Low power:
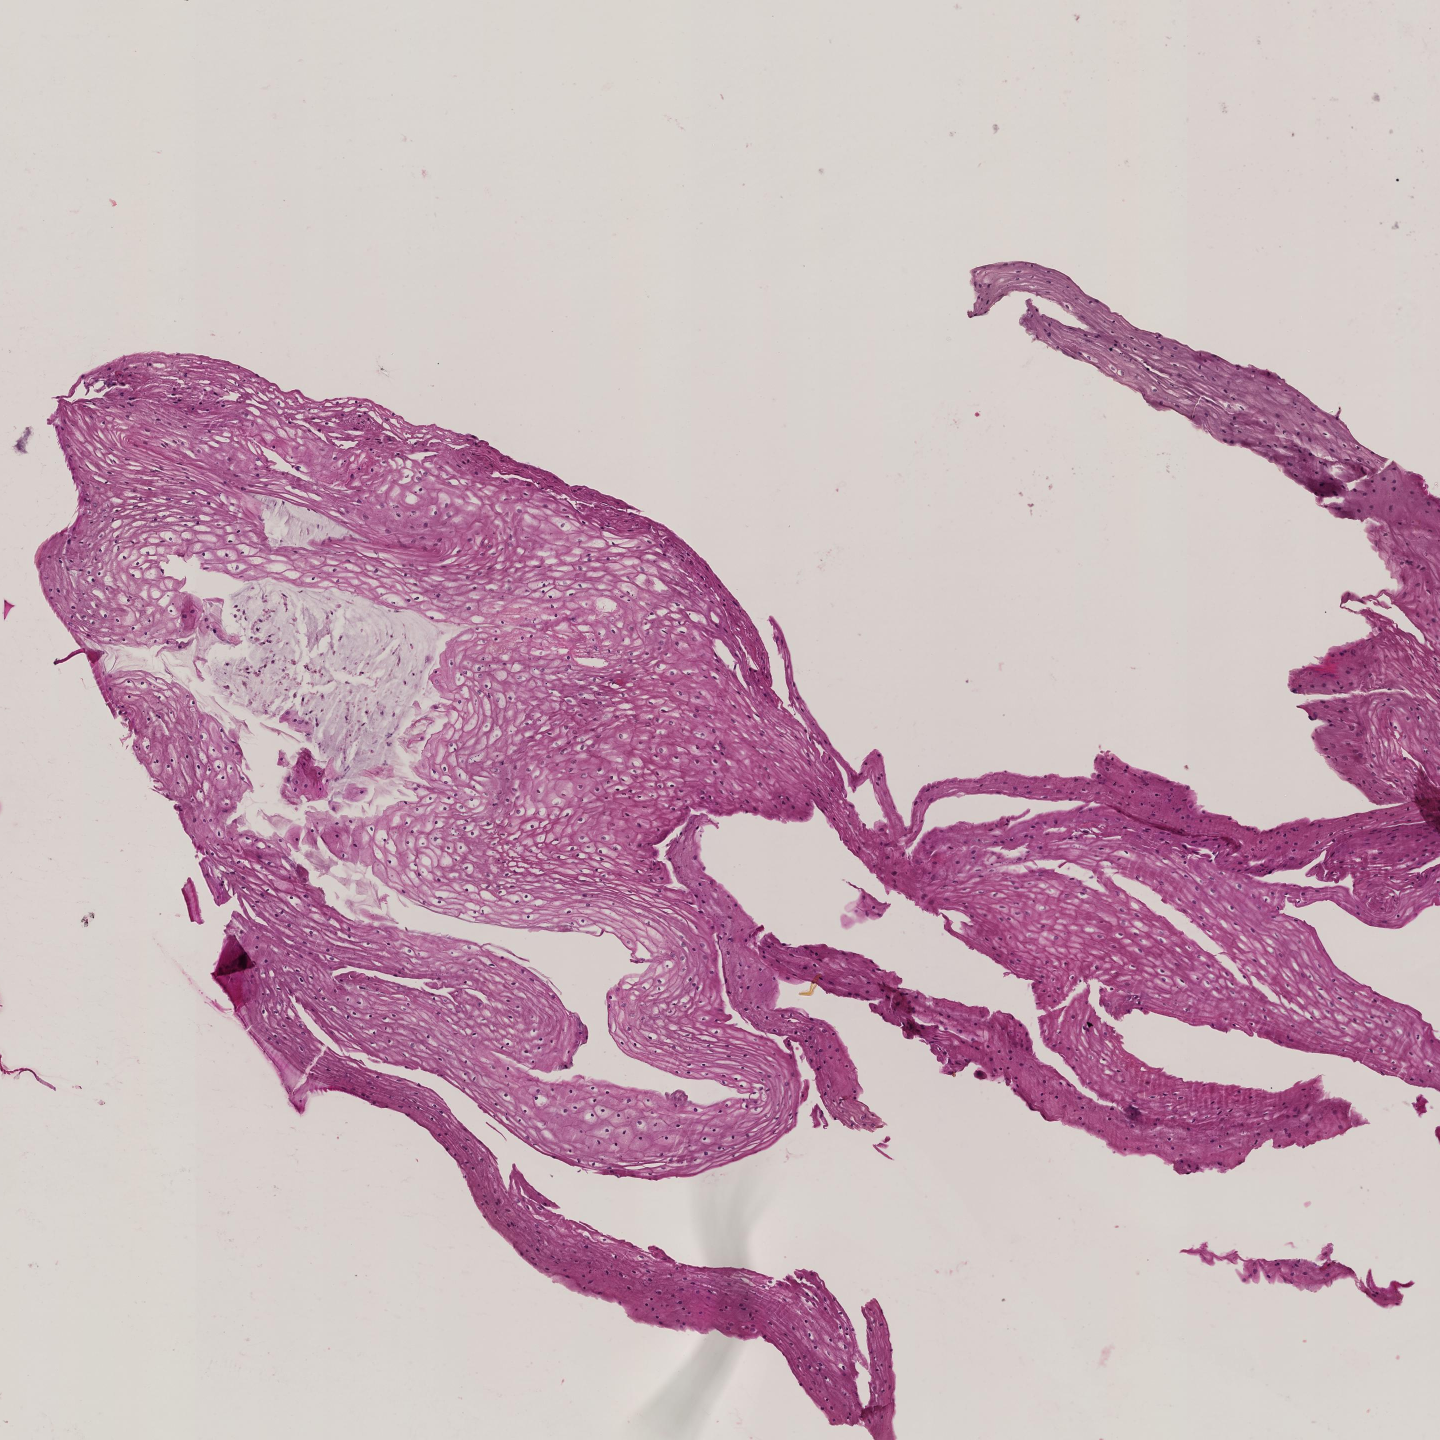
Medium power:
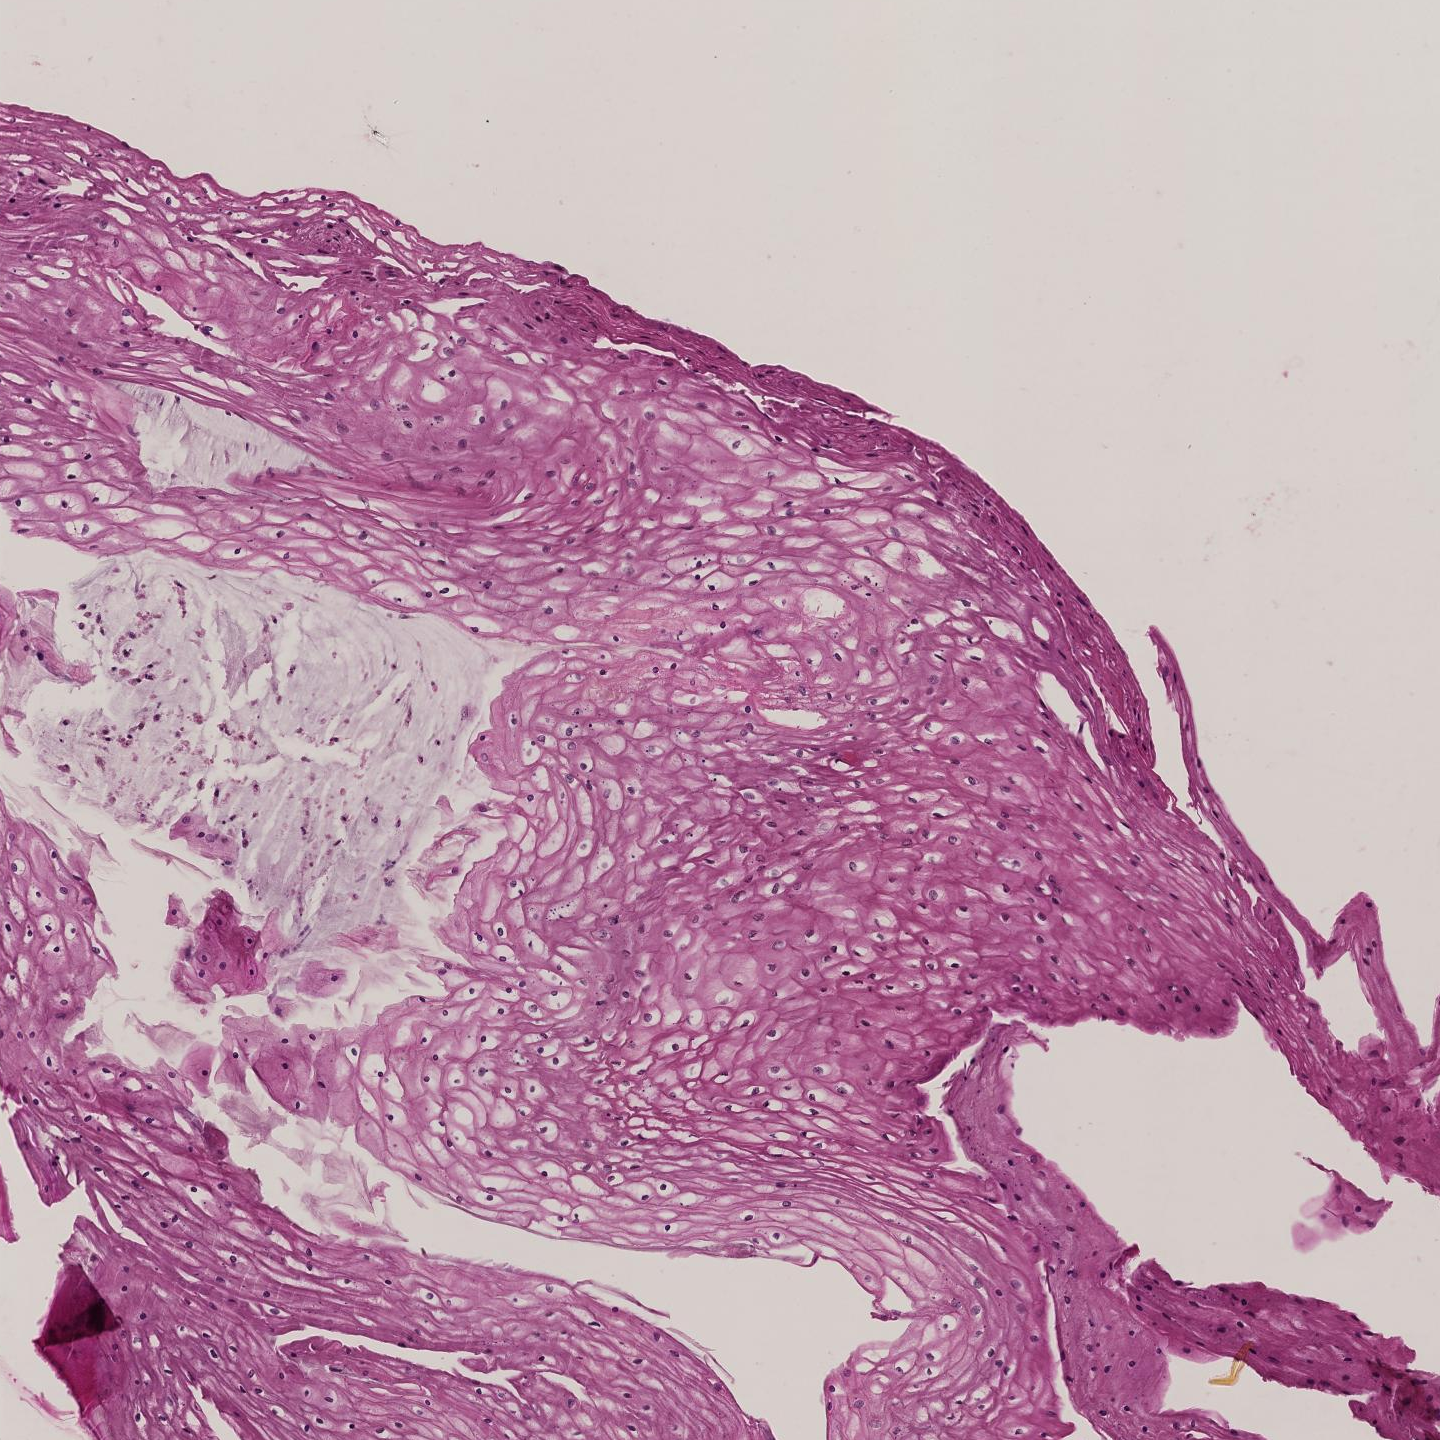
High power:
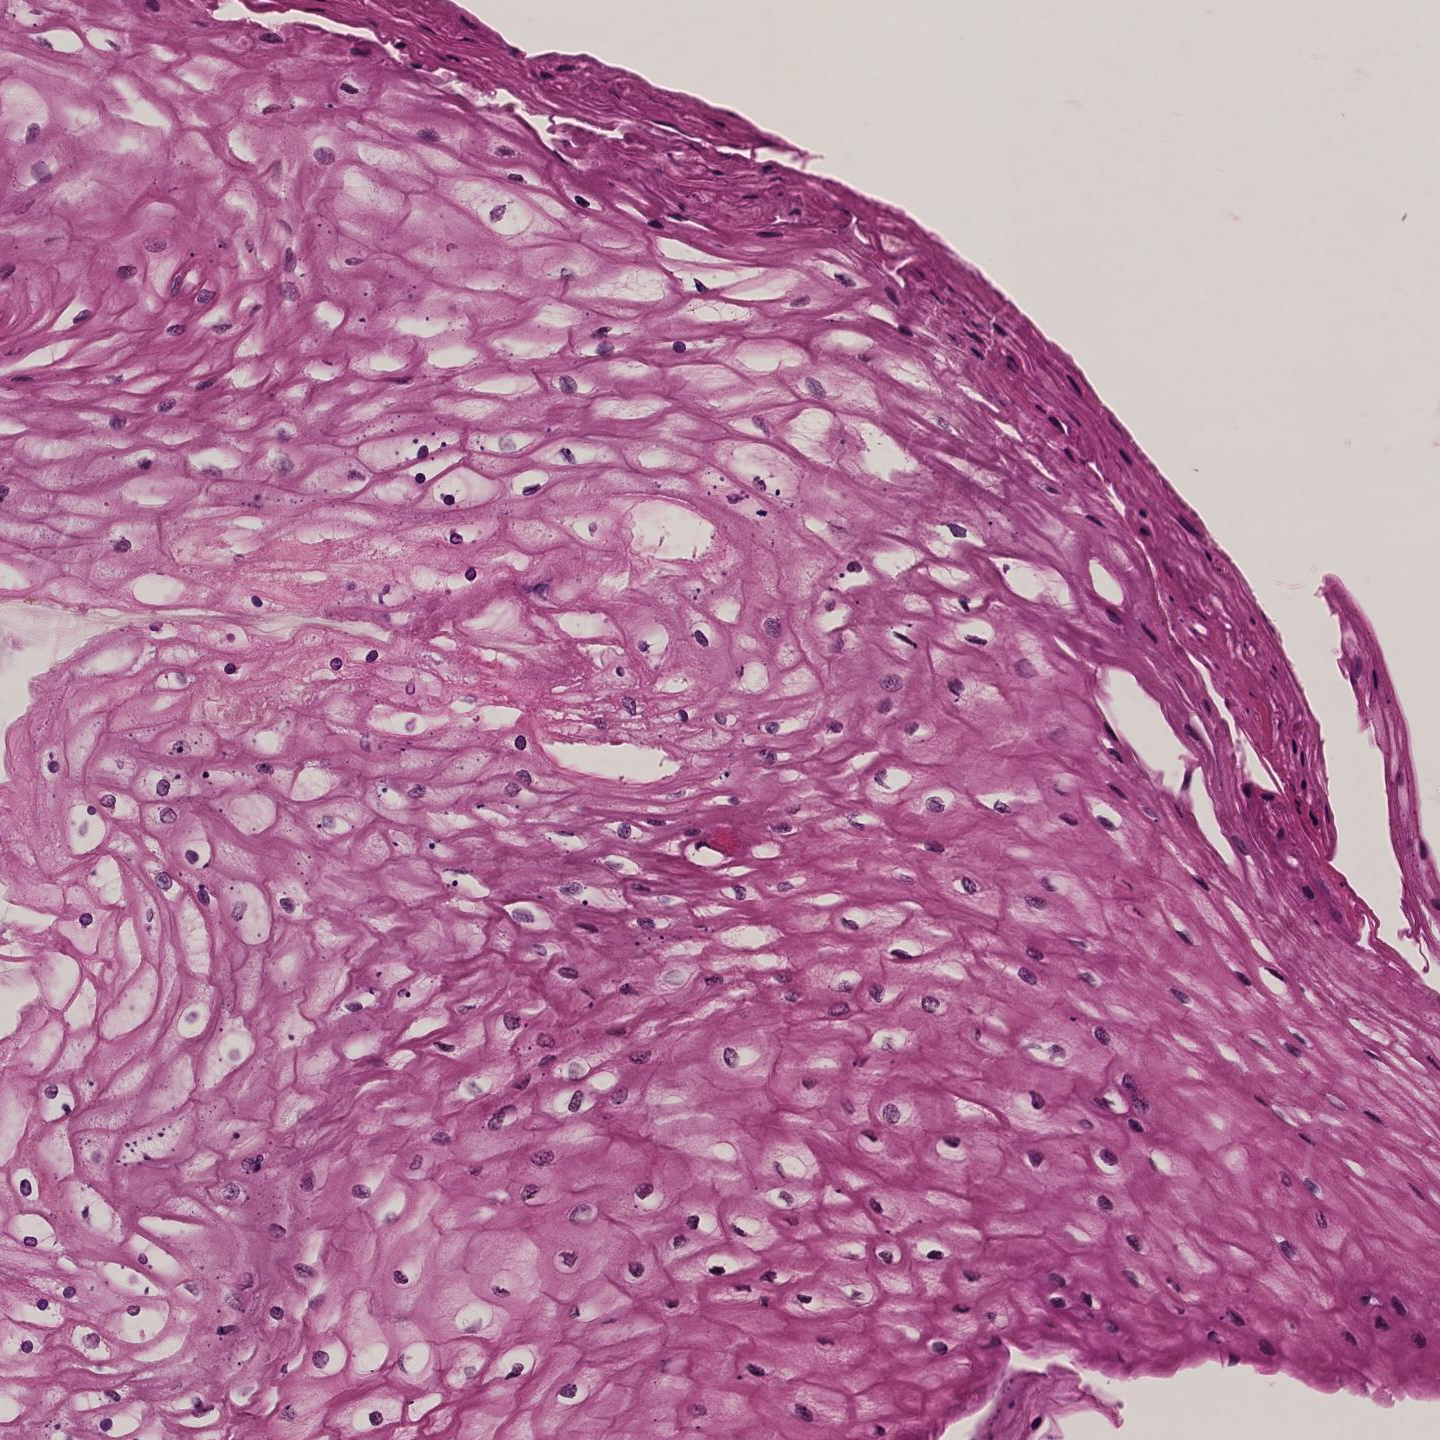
Cervical biopsy.
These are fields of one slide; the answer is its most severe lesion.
Most severe finding on the slide: benign (normal or subnormal).